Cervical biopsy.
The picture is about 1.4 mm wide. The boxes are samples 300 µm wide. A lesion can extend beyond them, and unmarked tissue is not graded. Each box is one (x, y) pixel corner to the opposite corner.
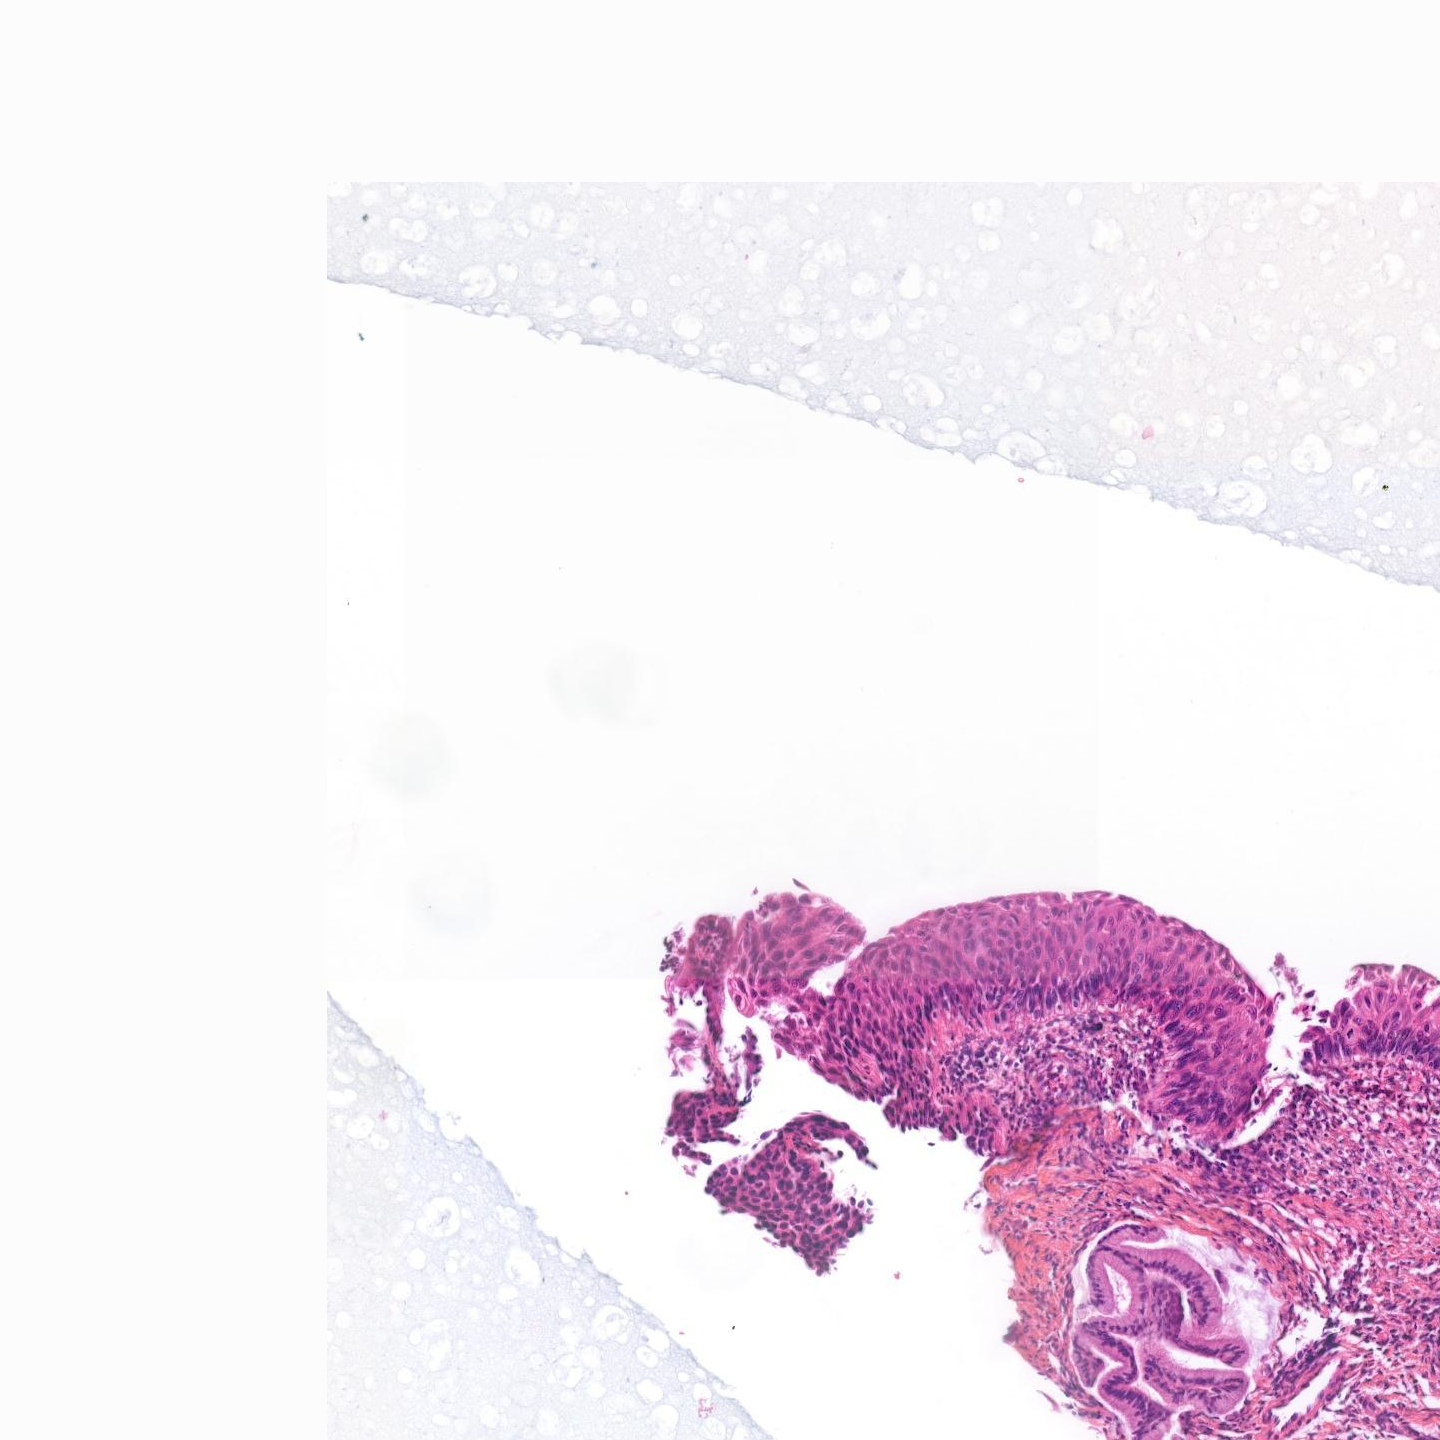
HSIL (high-grade squamous intraepithelial lesion): (784, 886) to (1094, 1195); (1044, 894) to (1354, 1203)